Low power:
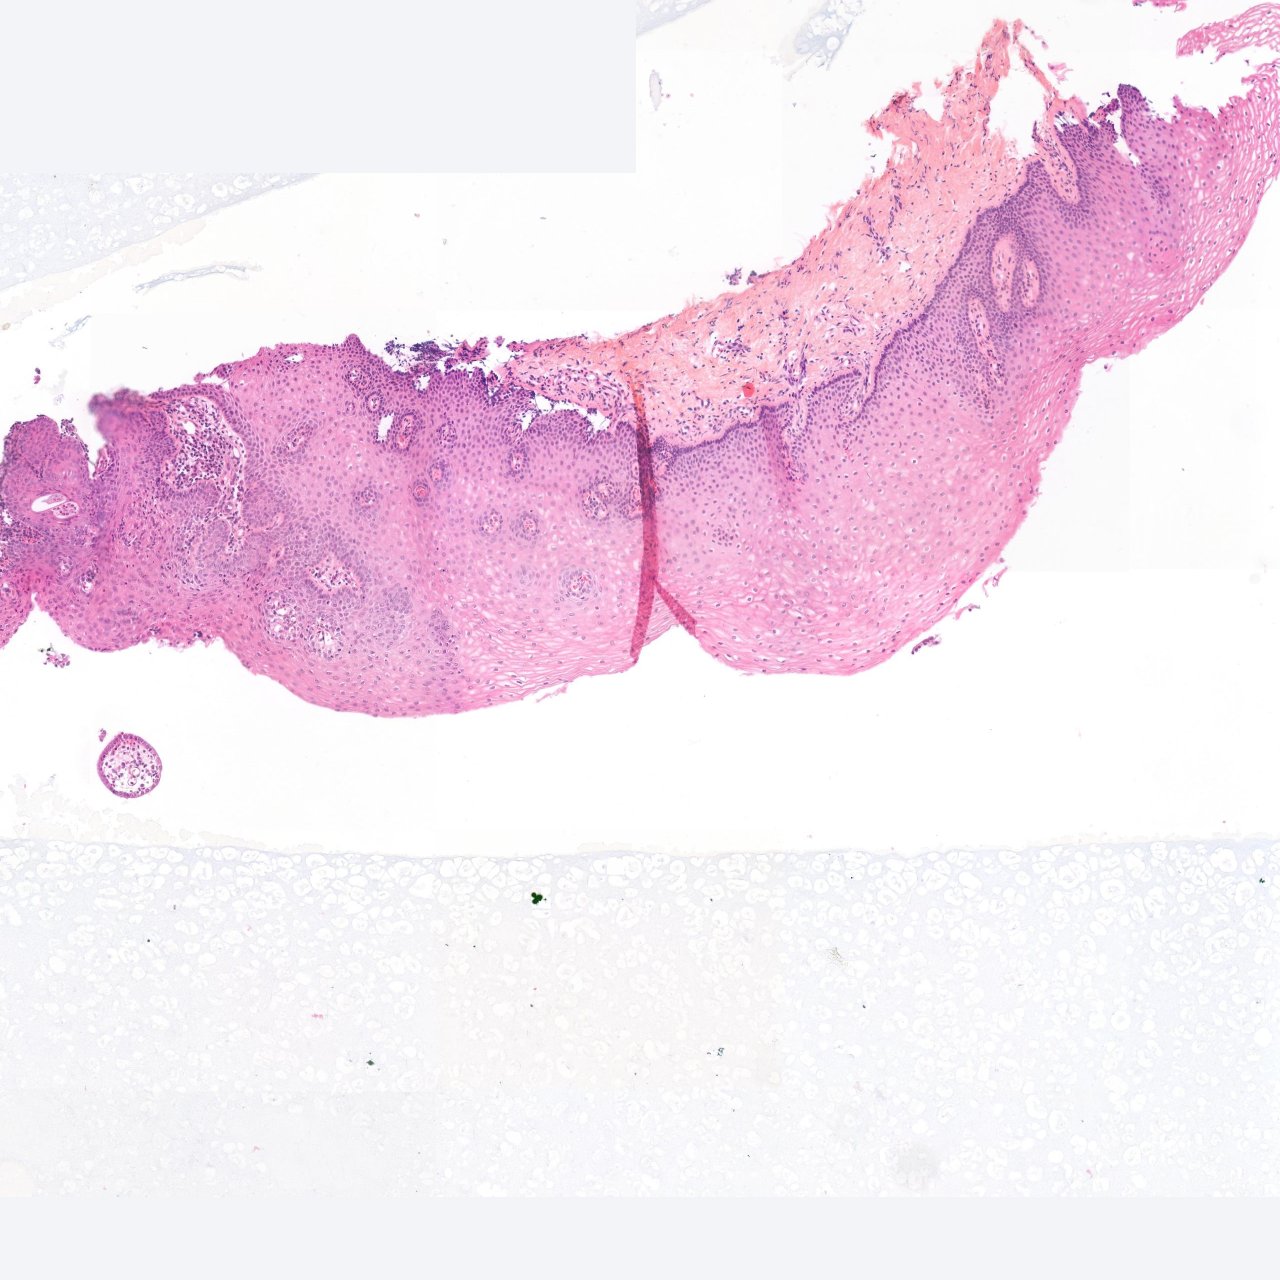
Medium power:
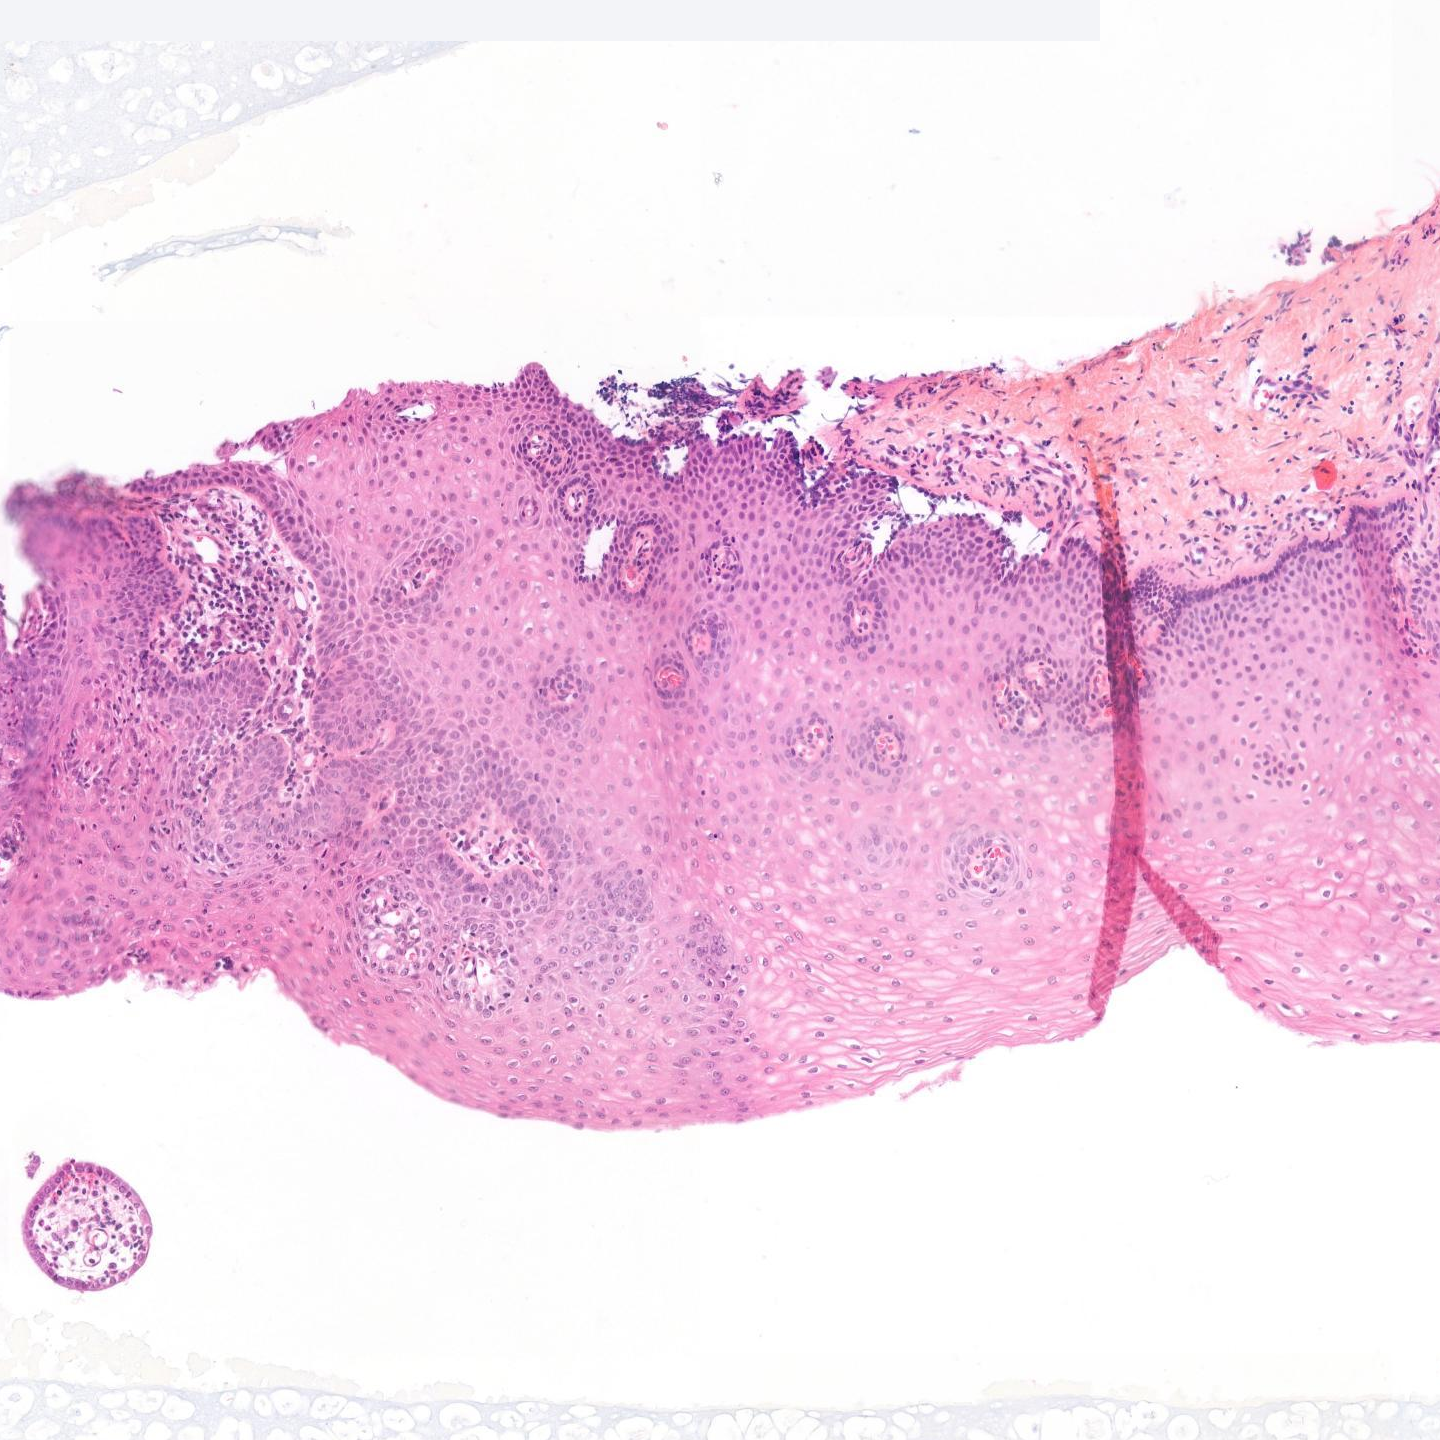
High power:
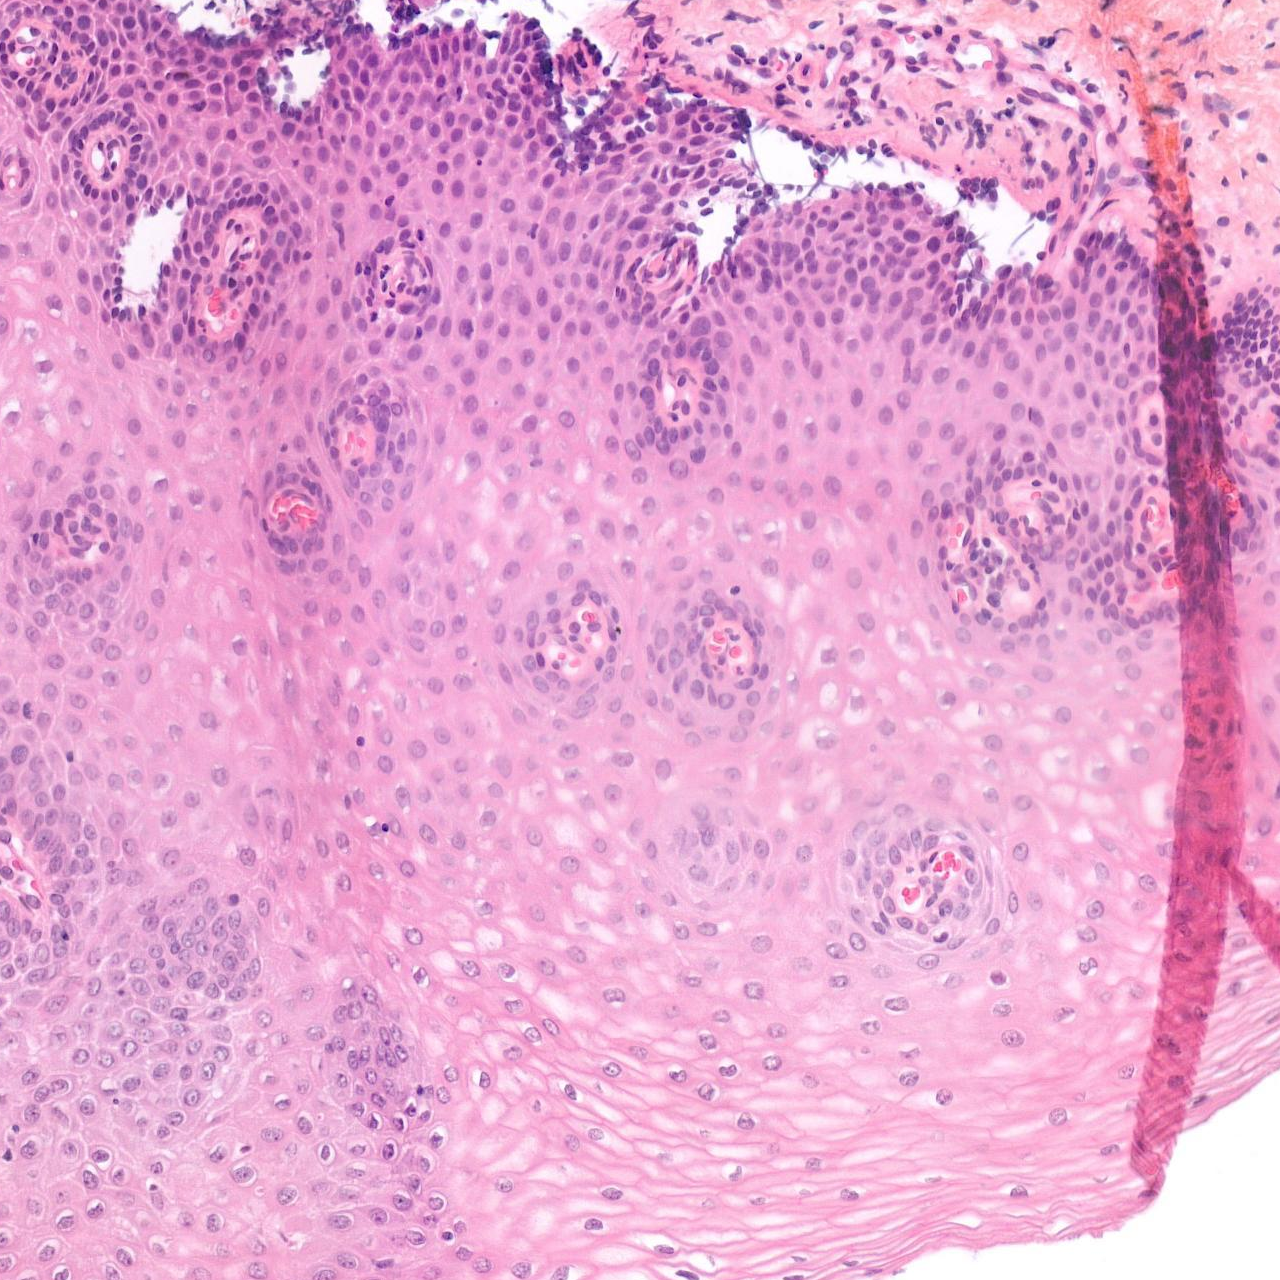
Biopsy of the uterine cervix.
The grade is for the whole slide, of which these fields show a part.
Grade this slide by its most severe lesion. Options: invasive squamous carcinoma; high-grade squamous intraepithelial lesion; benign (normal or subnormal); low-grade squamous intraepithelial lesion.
Low-grade squamous intraepithelial lesion.